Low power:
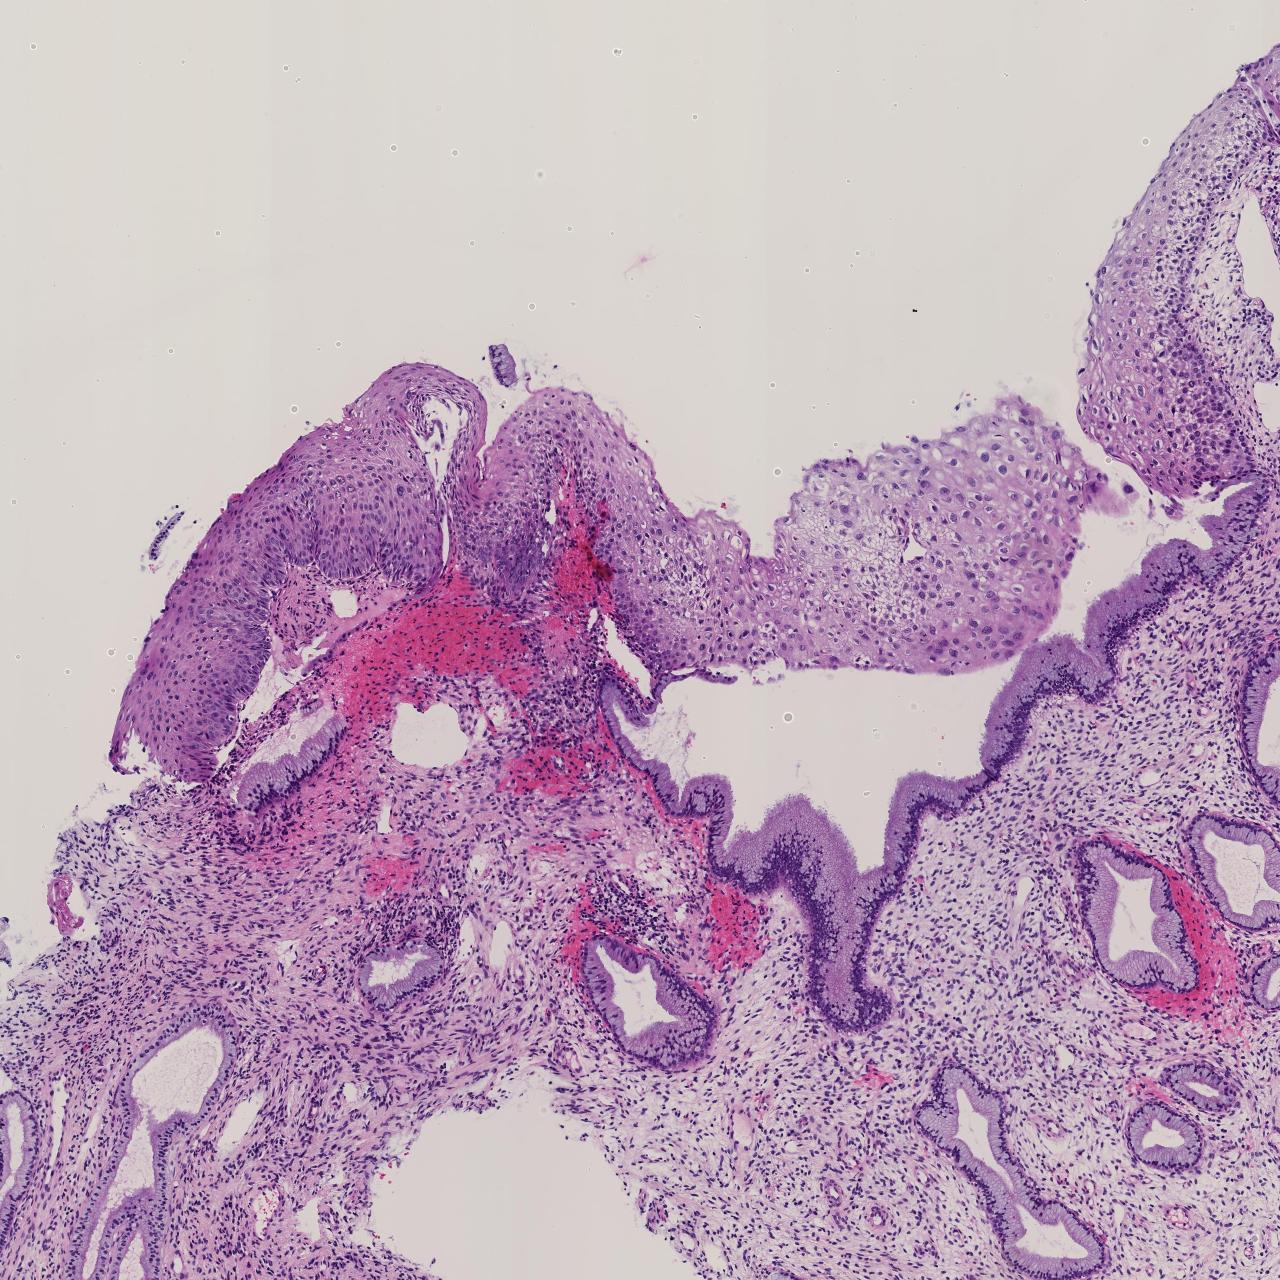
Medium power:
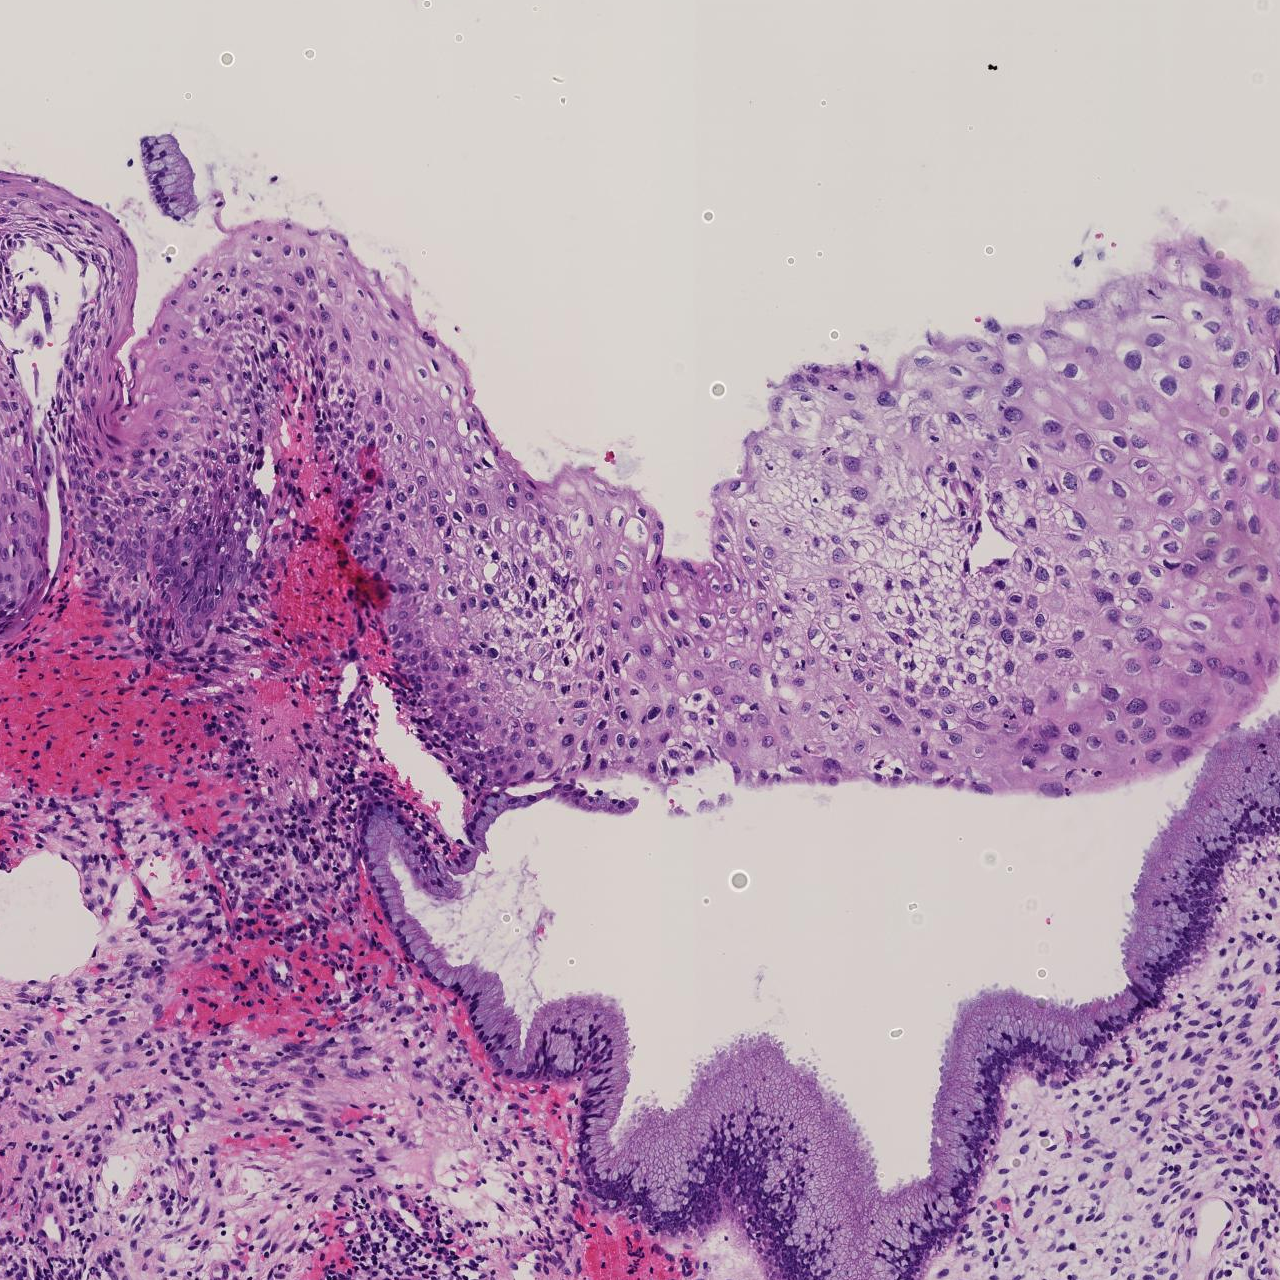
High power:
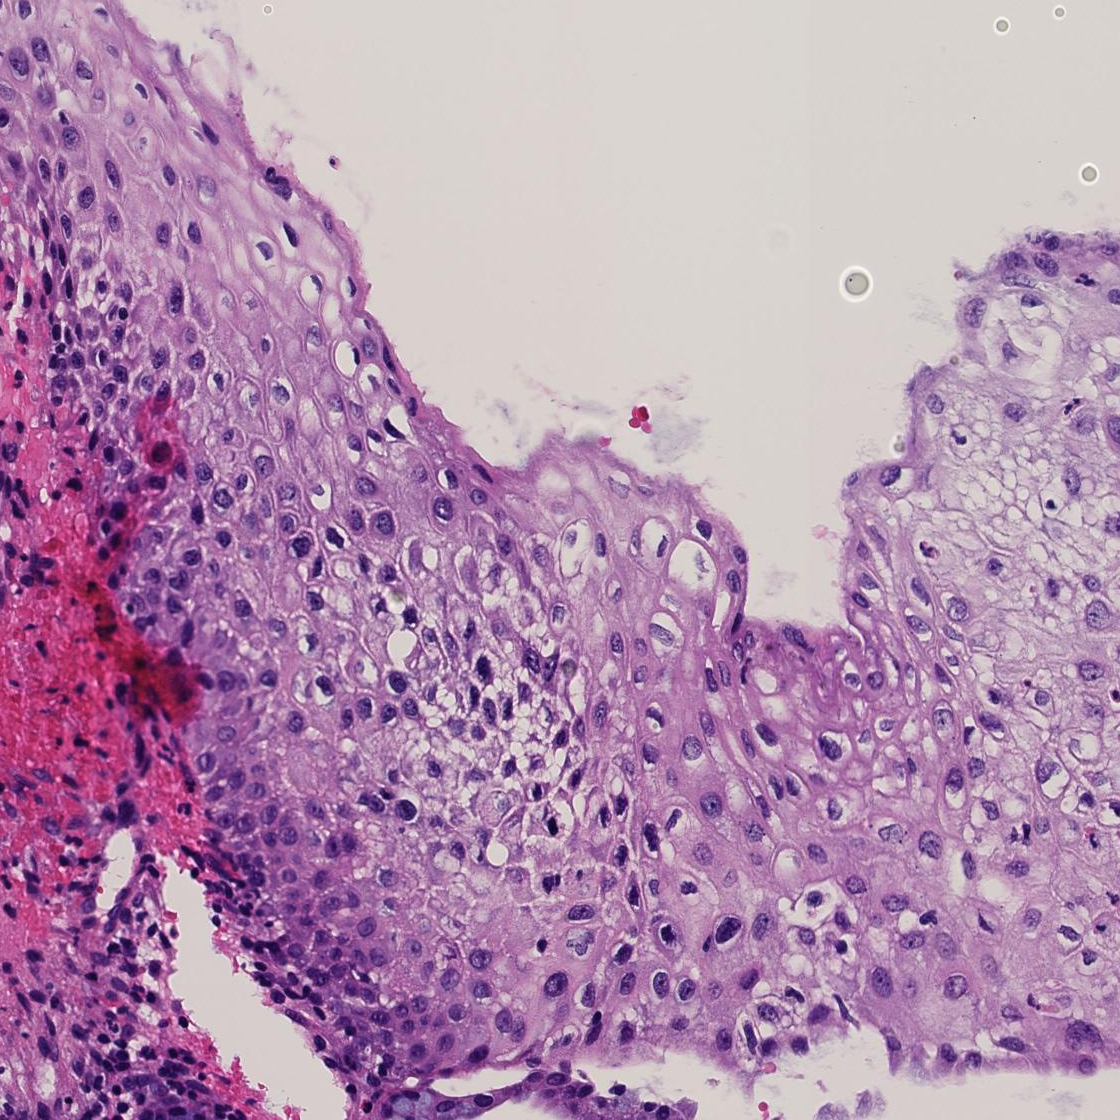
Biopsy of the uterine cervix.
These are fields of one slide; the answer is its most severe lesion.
Low-grade squamous intraepithelial lesion.